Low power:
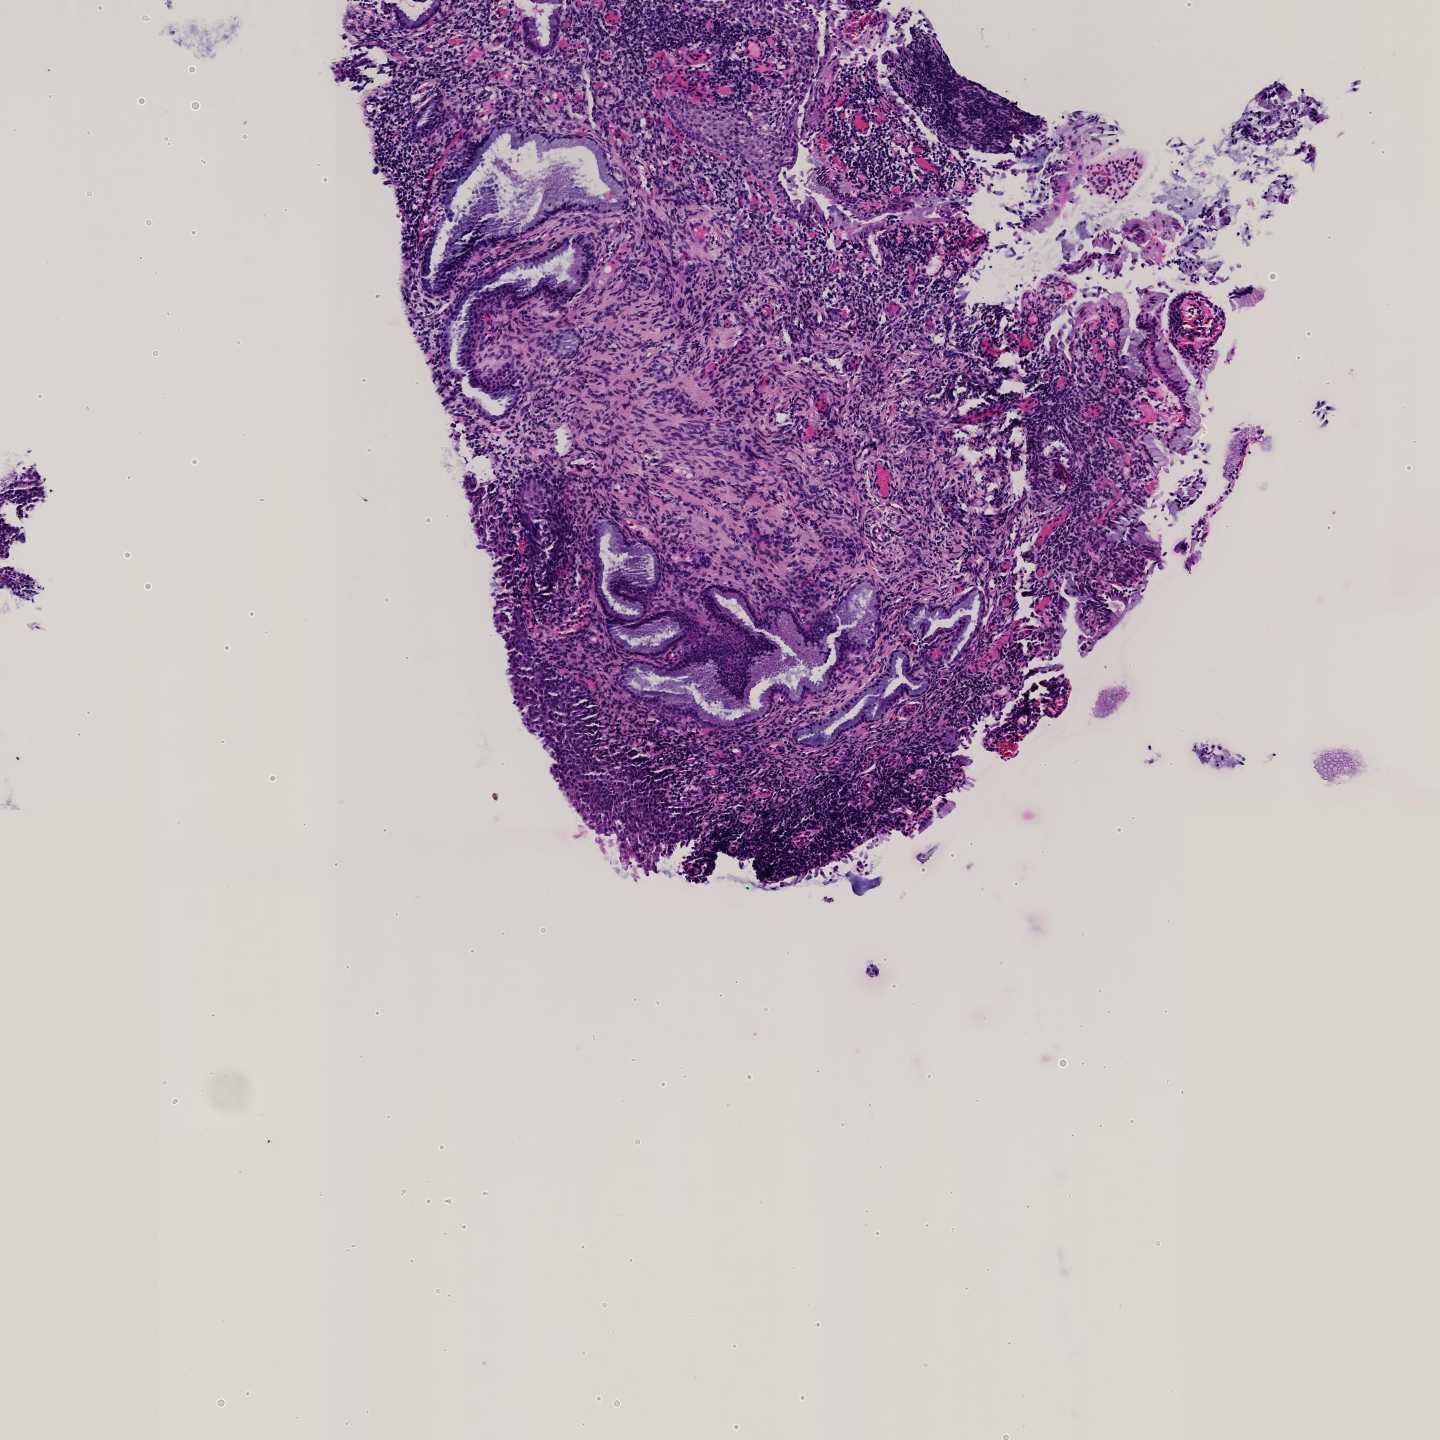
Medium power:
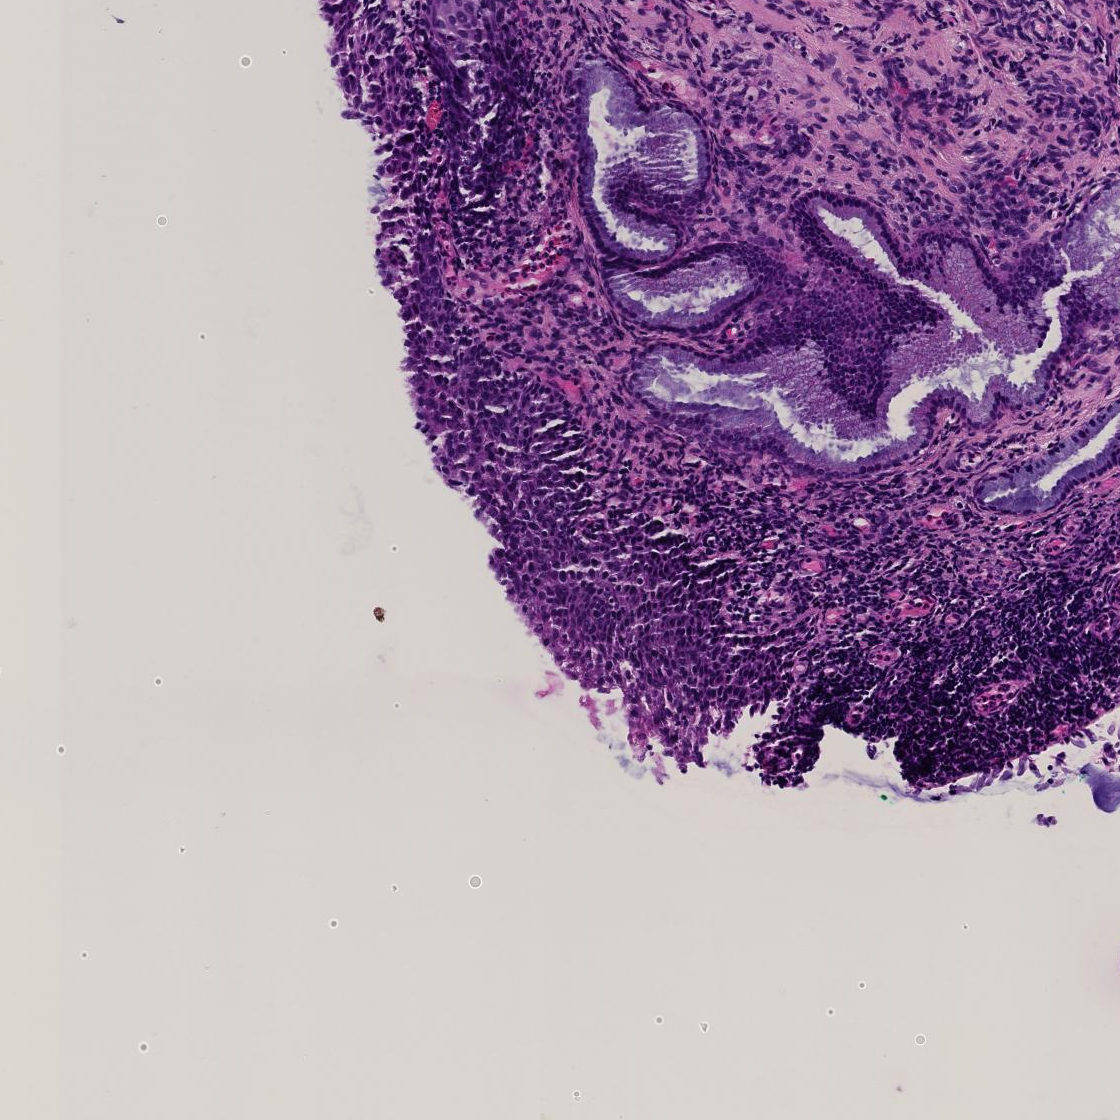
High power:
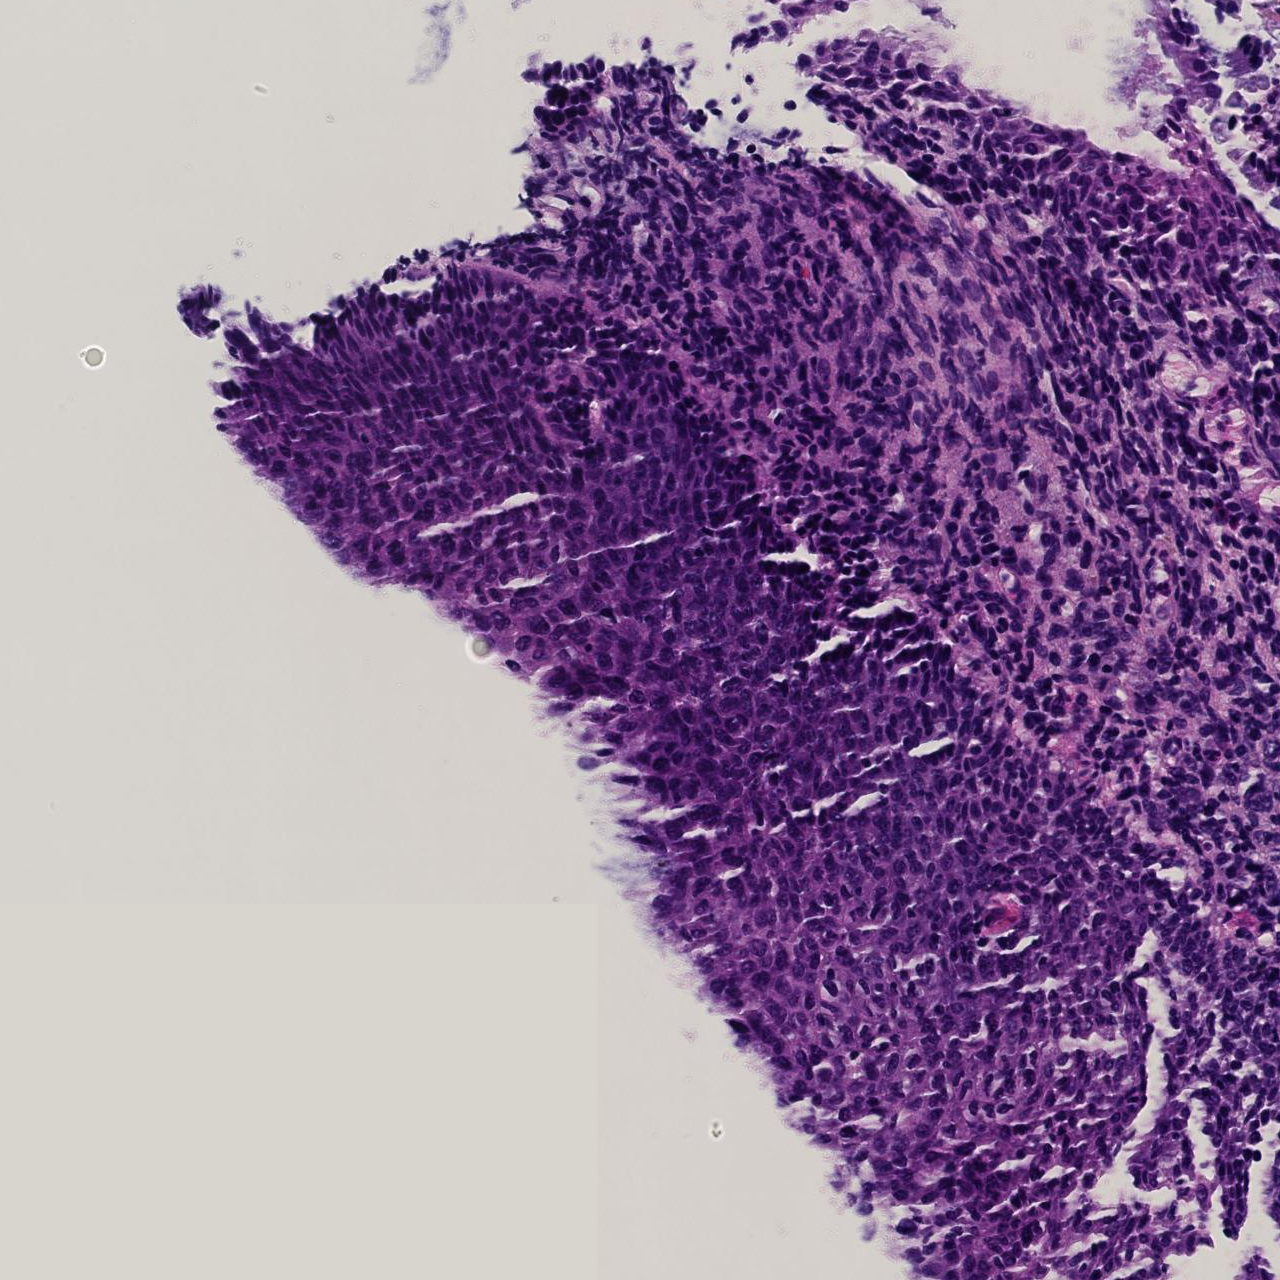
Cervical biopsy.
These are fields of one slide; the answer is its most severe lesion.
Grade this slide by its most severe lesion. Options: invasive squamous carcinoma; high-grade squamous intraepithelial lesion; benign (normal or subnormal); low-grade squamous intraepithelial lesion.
High-grade squamous intraepithelial lesion.